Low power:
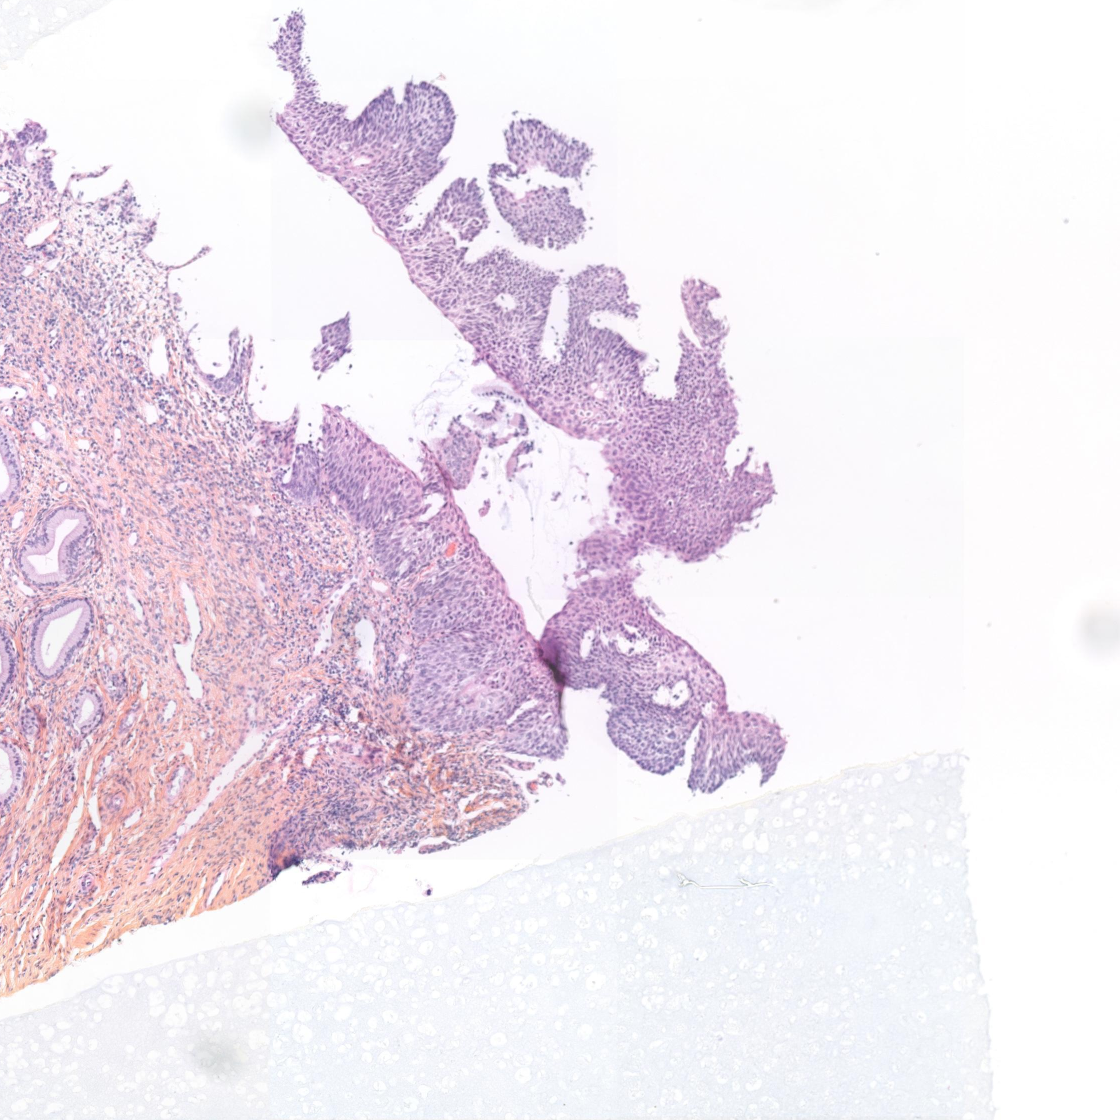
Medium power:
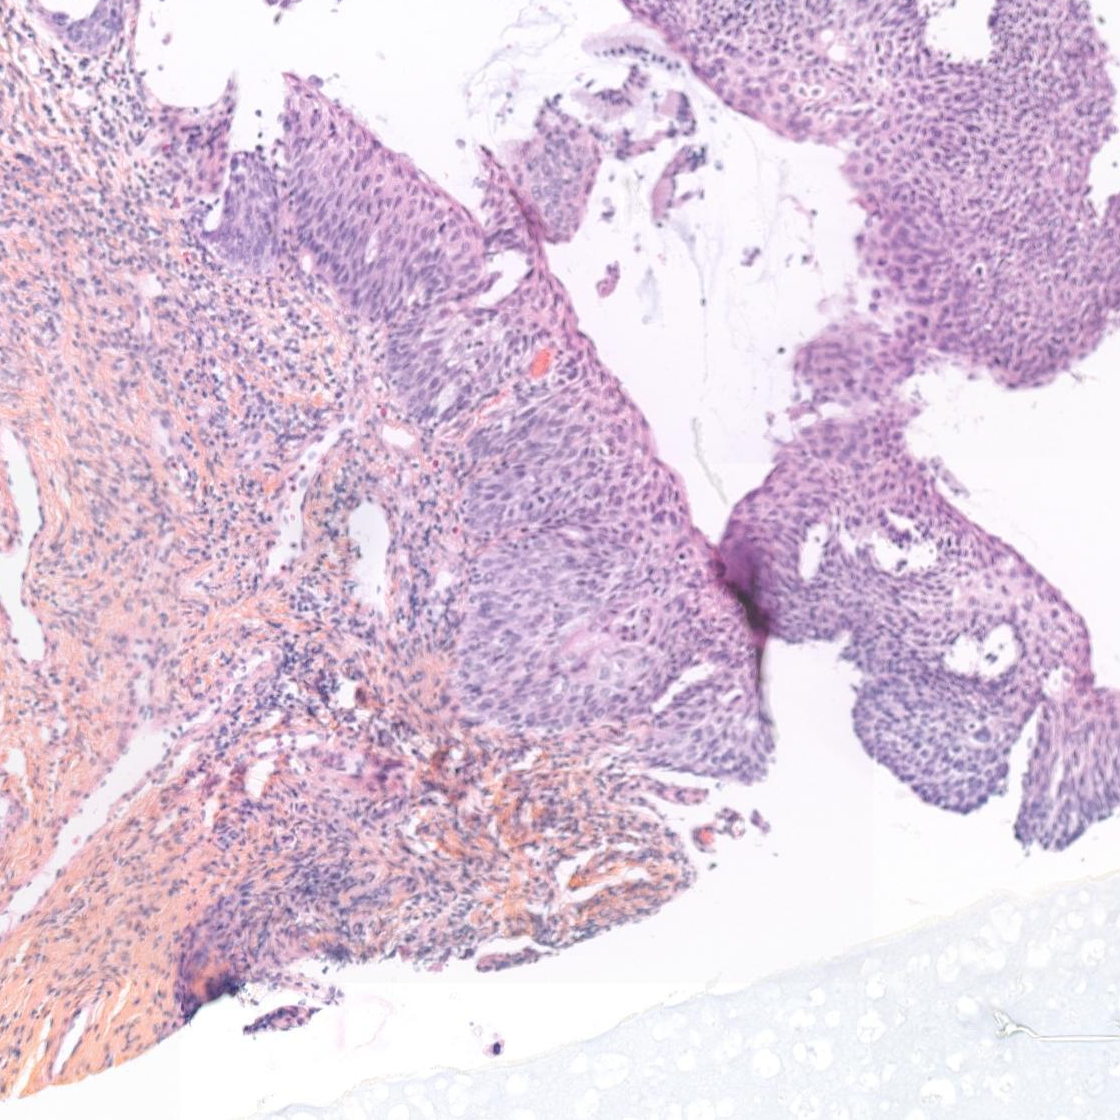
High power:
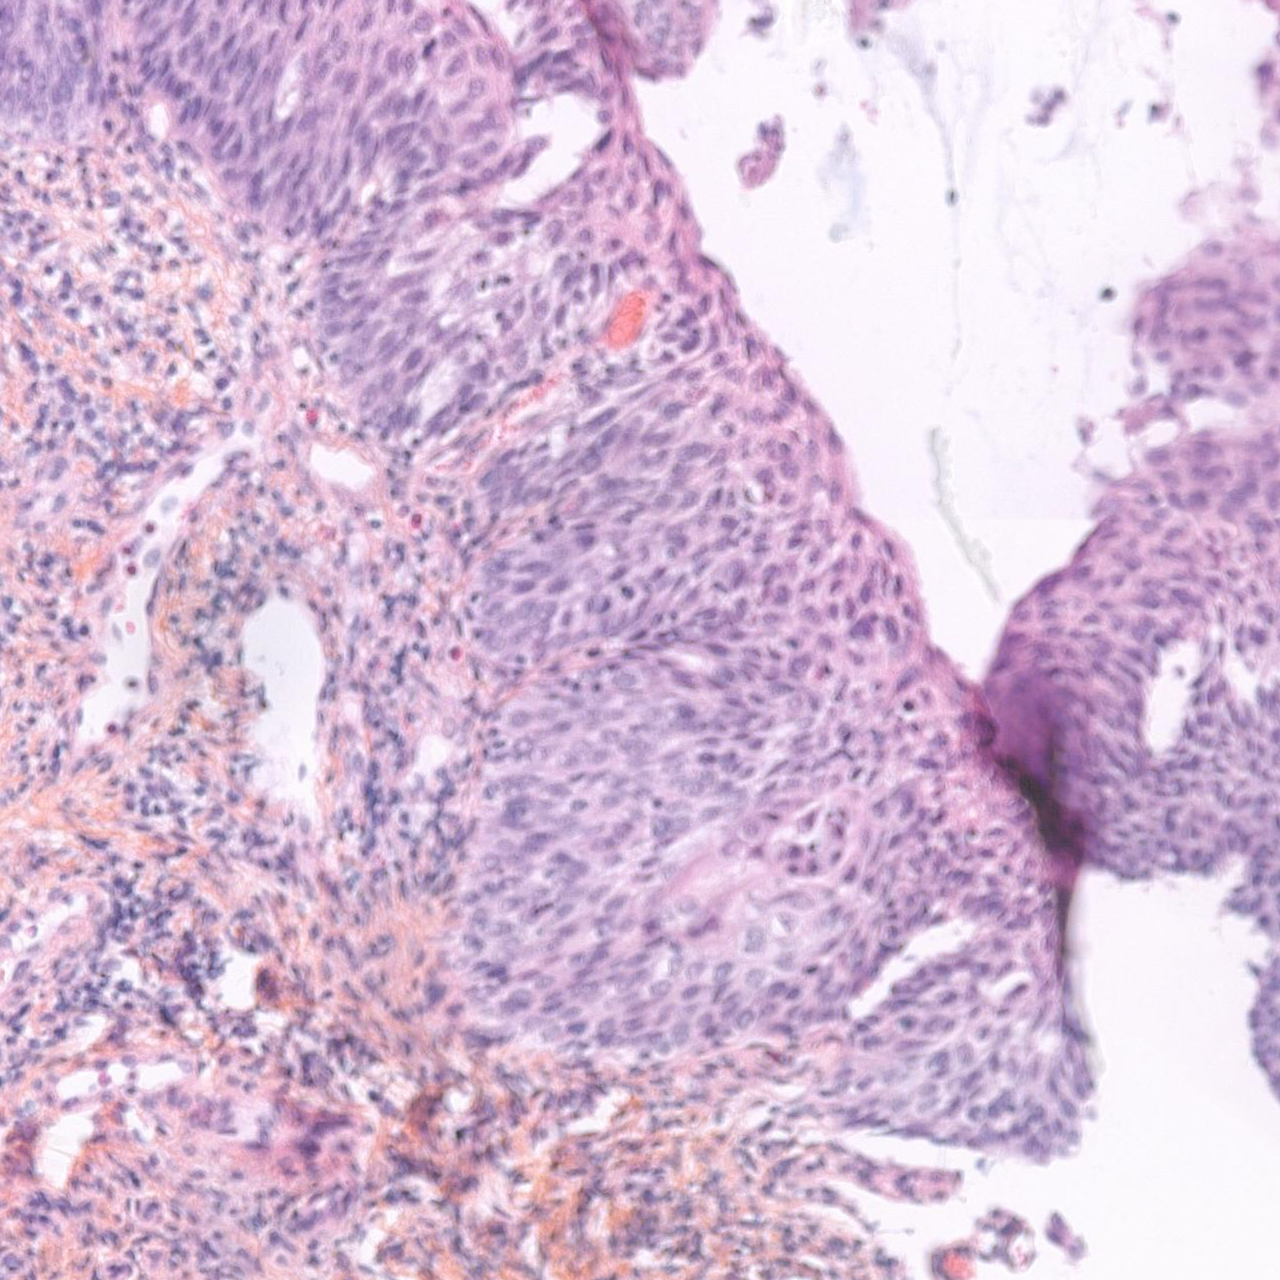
Cervical biopsy.
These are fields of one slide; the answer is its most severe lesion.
Slide grade: high-grade squamous intraepithelial lesion.